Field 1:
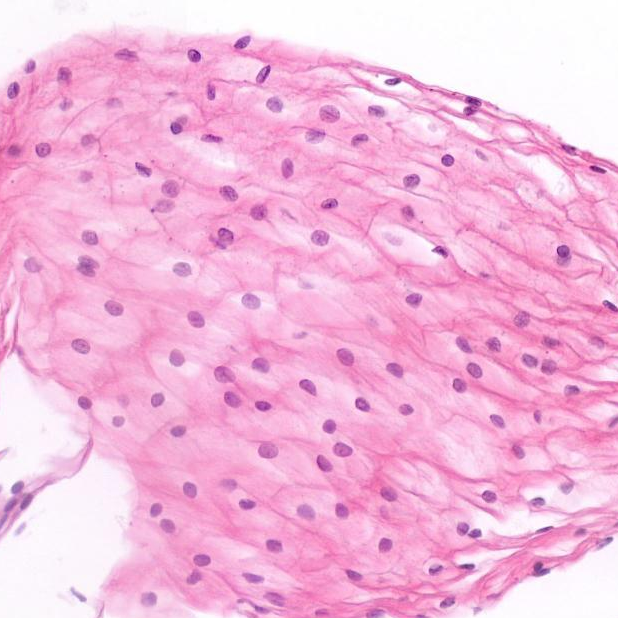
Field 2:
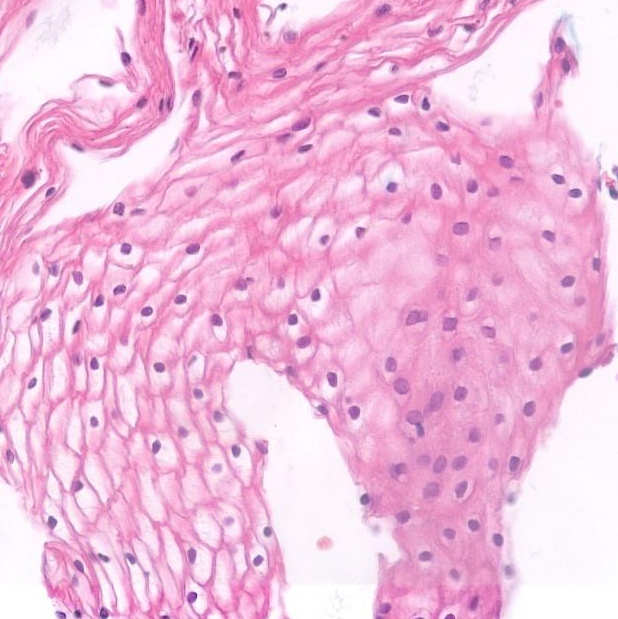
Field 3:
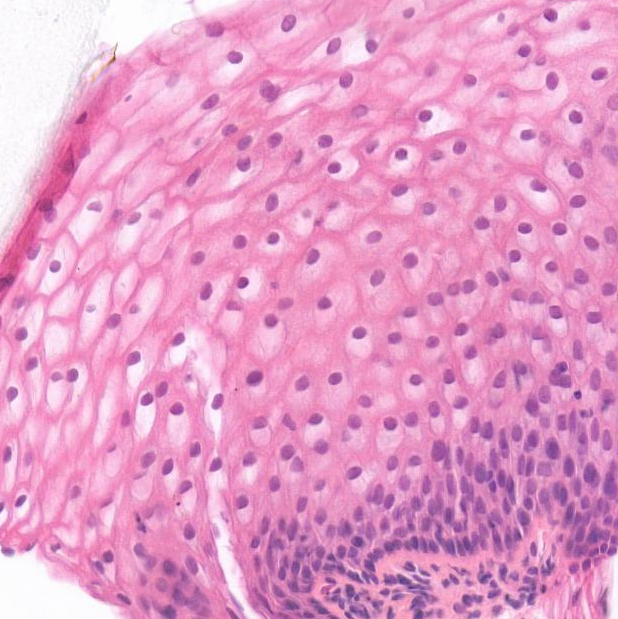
Cervical biopsy.
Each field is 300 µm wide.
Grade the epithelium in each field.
Field 1: benign (normal or subnormal).
Field 2: benign (normal or subnormal).
Field 3: benign (normal or subnormal).